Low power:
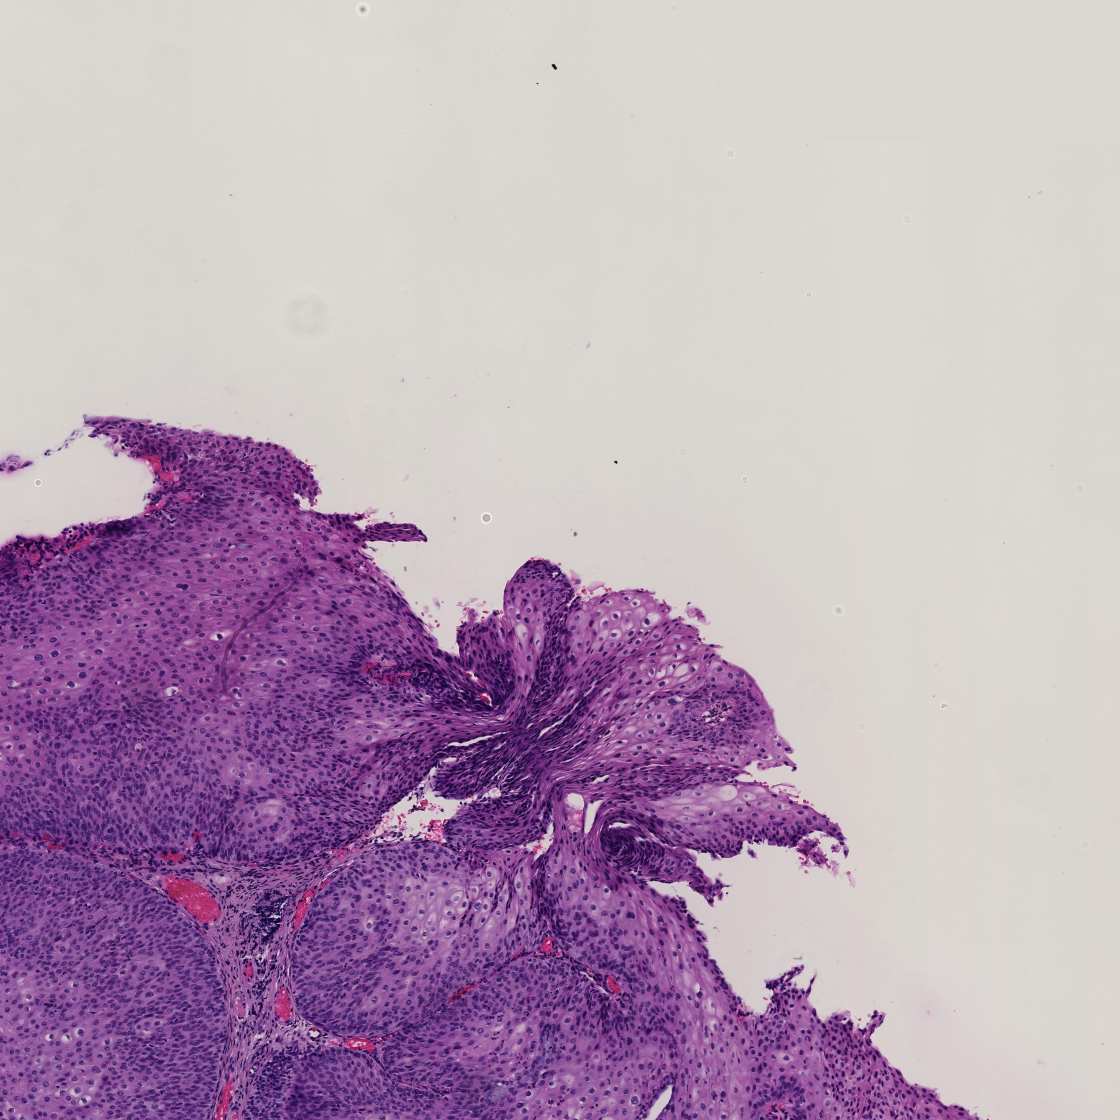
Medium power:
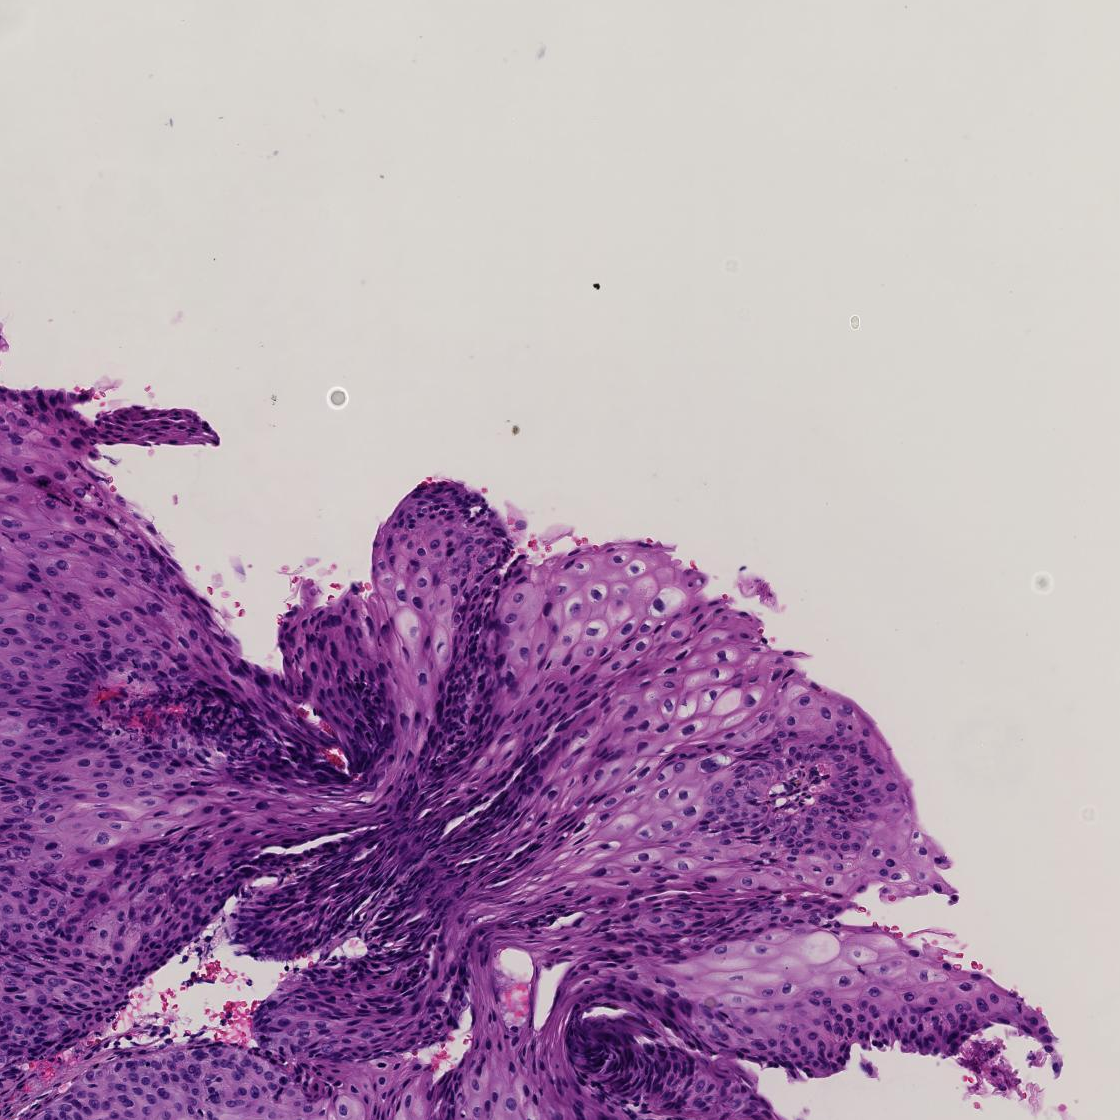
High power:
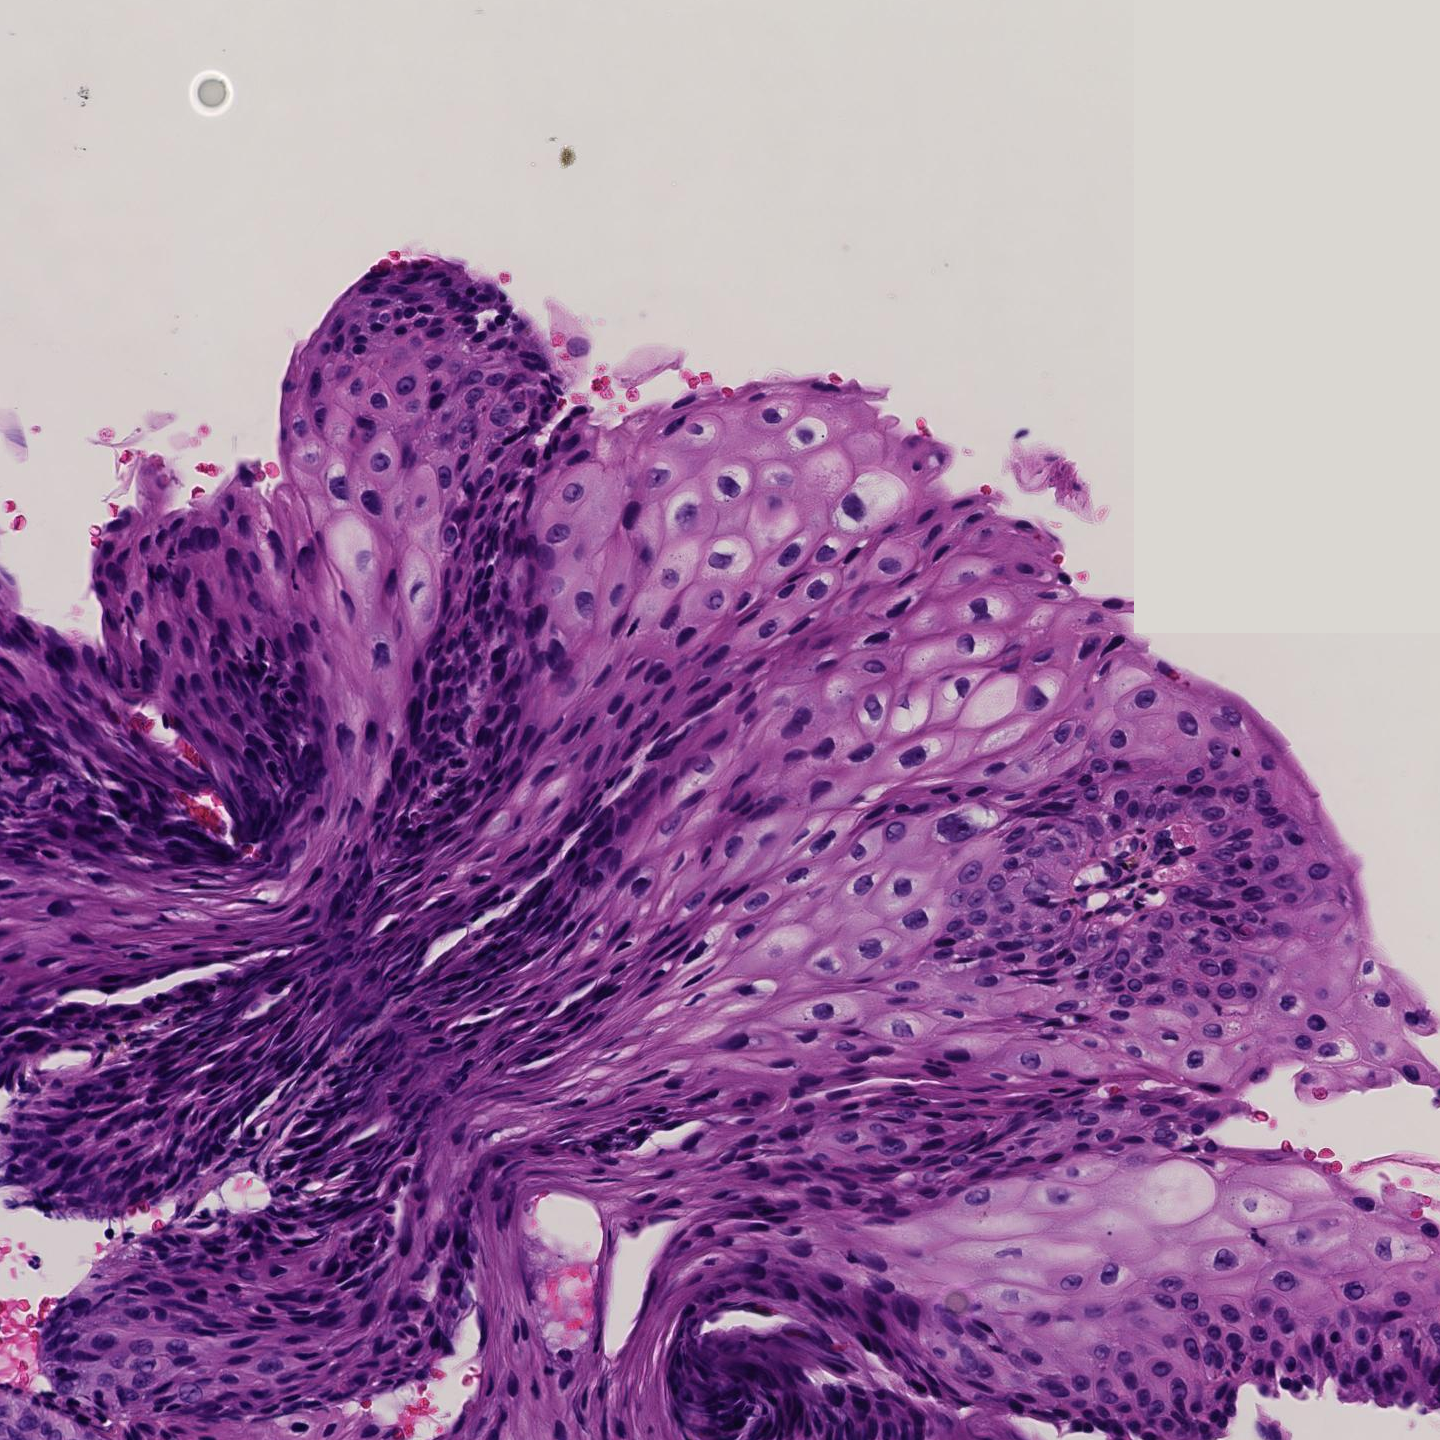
Biopsy of the uterine cervix.
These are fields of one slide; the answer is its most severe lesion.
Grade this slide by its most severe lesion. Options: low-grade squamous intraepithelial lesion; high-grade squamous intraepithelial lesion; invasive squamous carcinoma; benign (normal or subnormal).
Low-grade squamous intraepithelial lesion.